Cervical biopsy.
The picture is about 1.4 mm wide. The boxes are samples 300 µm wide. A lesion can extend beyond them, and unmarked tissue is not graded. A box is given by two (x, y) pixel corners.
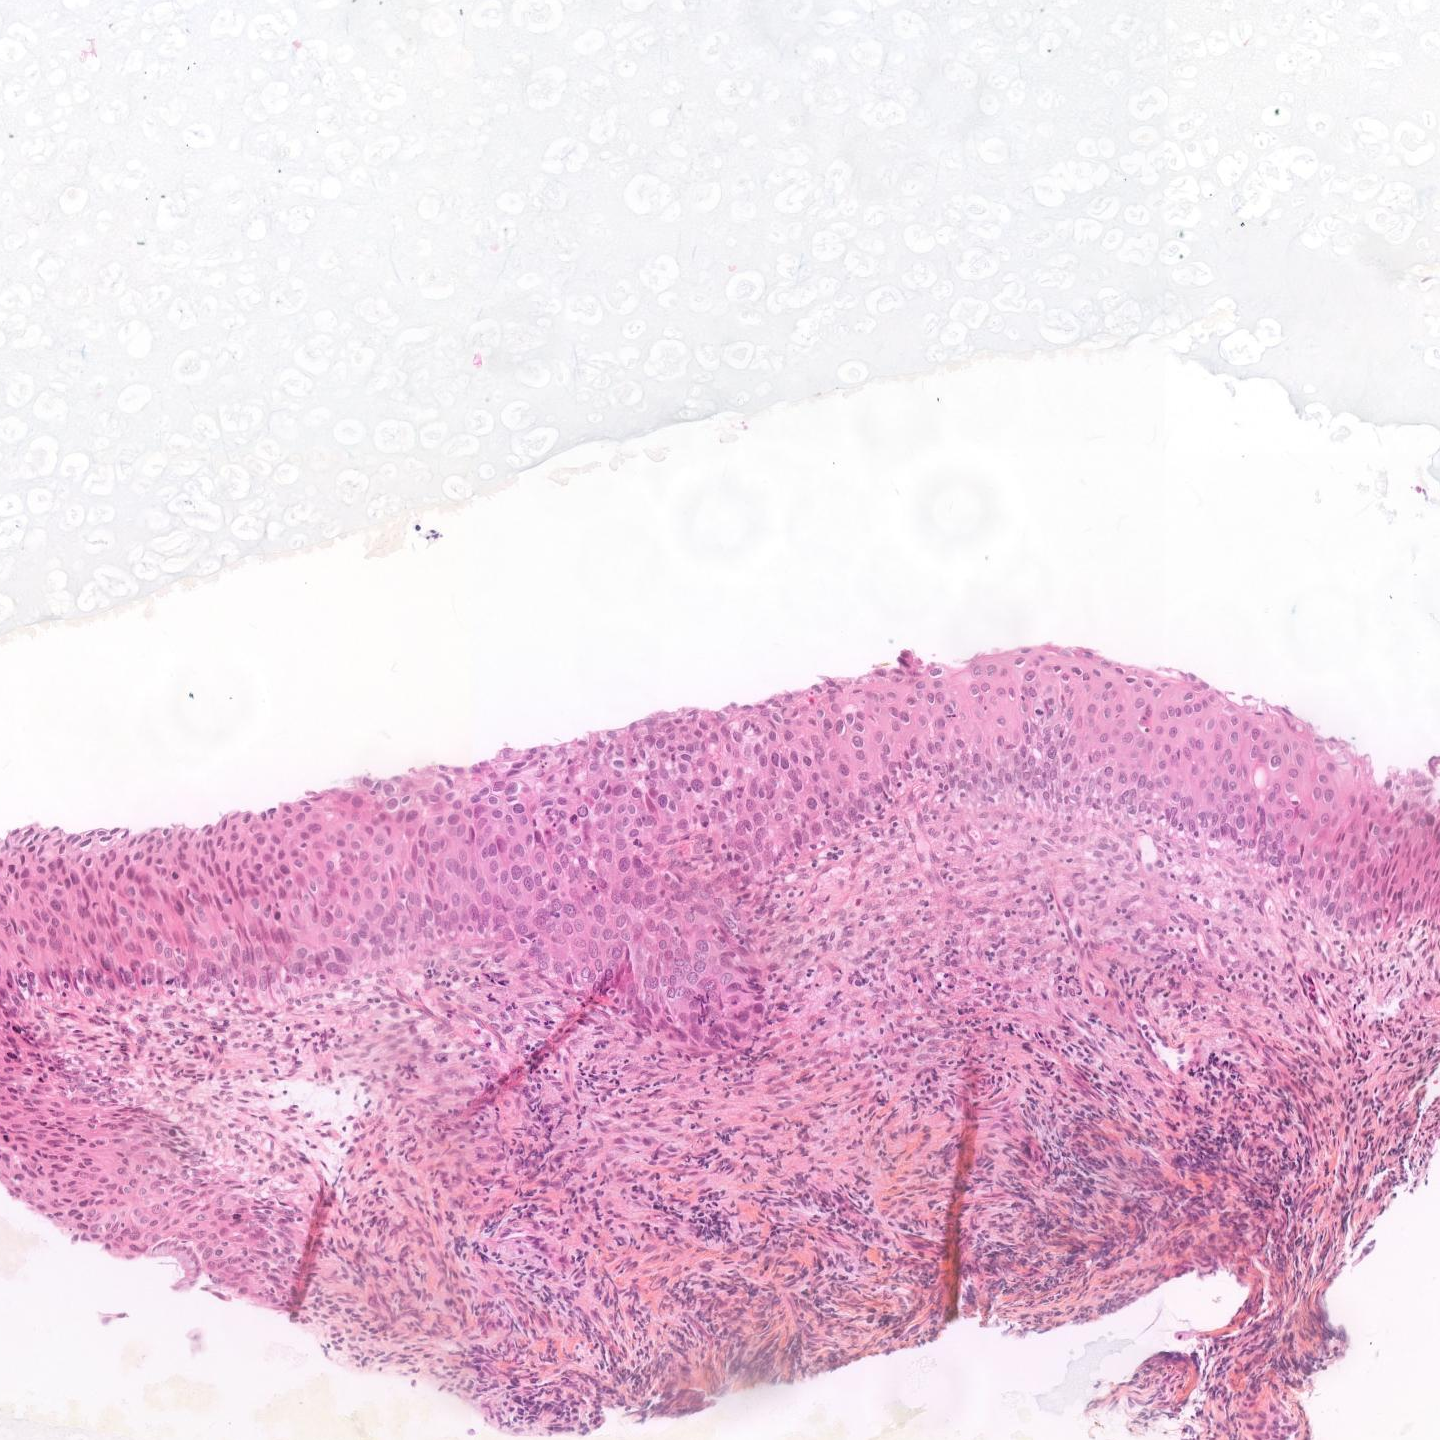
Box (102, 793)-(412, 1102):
High-grade squamous intraepithelial lesion.
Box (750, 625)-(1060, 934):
High-grade squamous intraepithelial lesion.
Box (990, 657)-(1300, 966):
High-grade squamous intraepithelial lesion.
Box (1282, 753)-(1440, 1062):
High-grade squamous intraepithelial lesion.
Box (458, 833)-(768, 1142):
High-grade squamous intraepithelial lesion.